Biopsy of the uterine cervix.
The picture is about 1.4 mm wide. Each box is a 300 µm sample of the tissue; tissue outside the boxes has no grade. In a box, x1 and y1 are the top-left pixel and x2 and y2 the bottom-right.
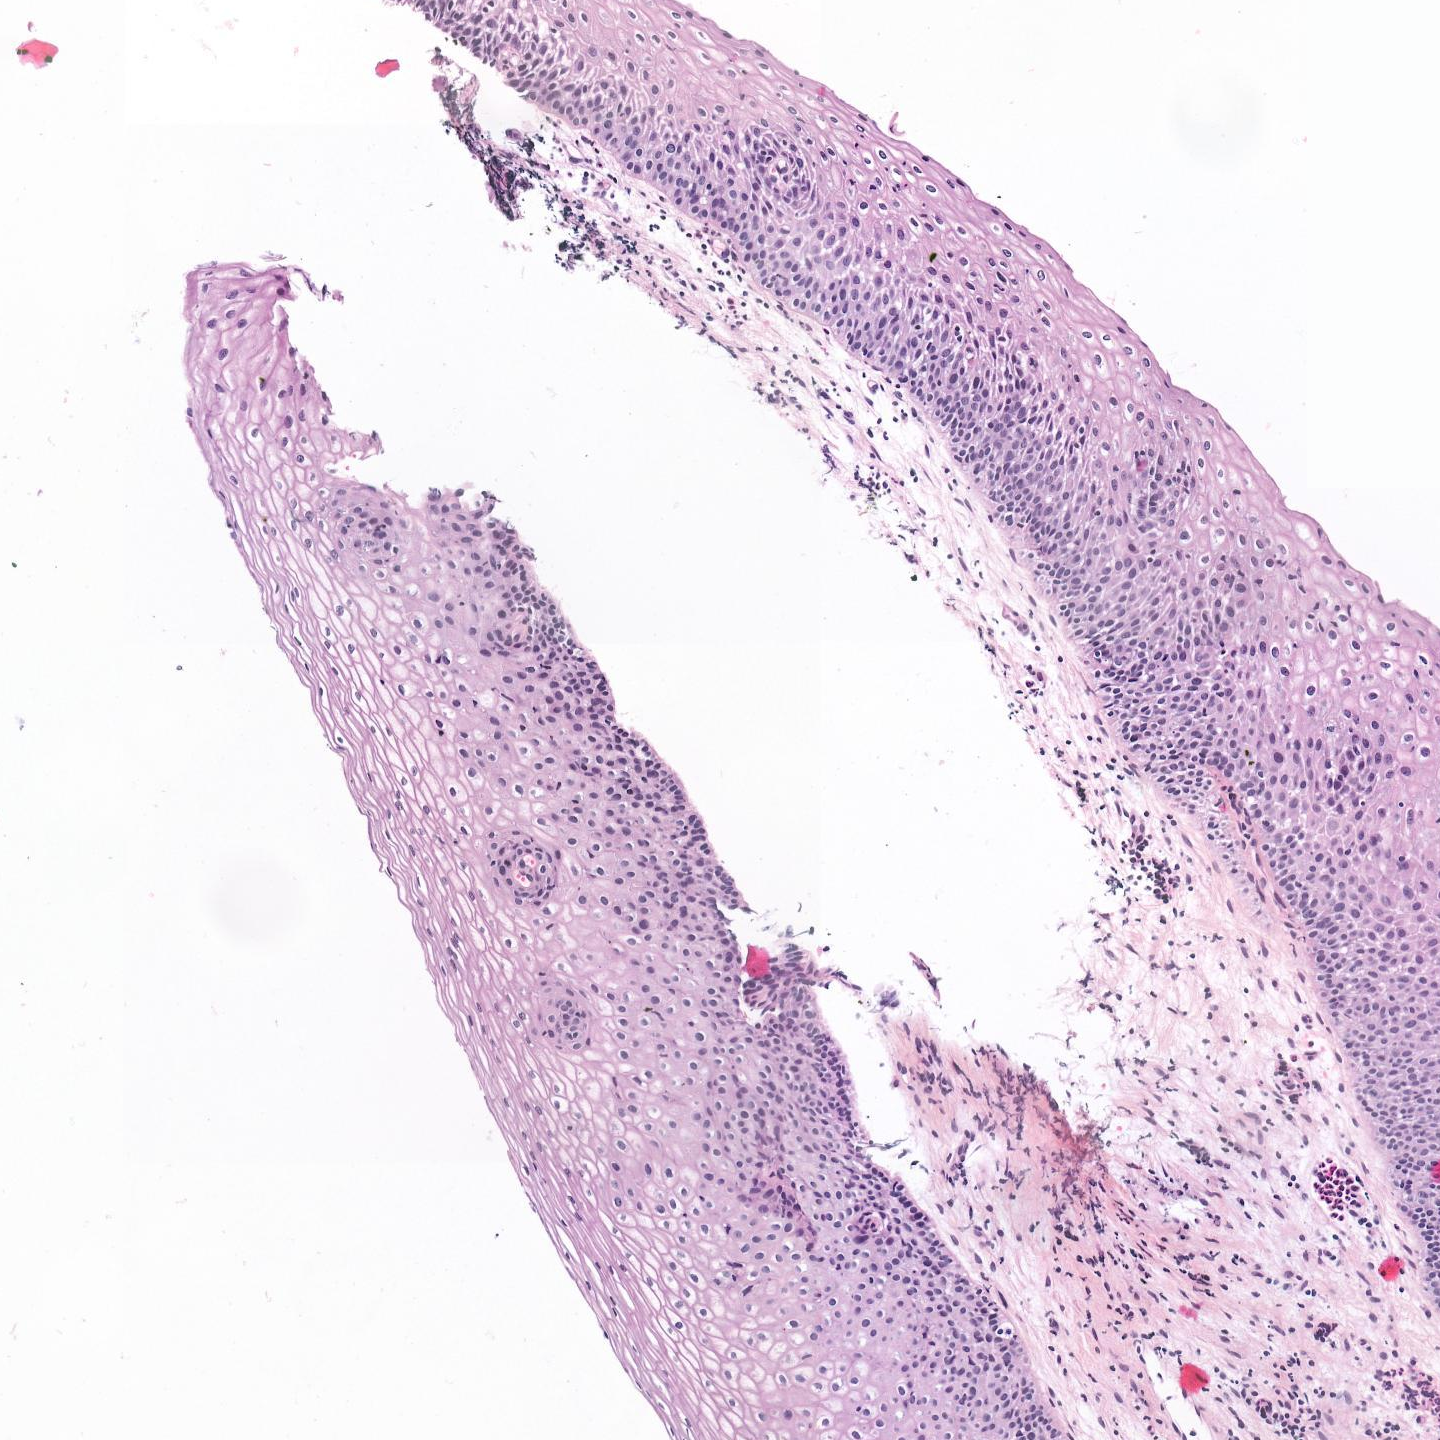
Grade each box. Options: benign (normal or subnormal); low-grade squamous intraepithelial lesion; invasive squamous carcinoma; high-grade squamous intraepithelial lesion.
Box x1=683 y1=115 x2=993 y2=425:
Benign (normal or subnormal).
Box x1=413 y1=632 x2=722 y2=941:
Benign (normal or subnormal).